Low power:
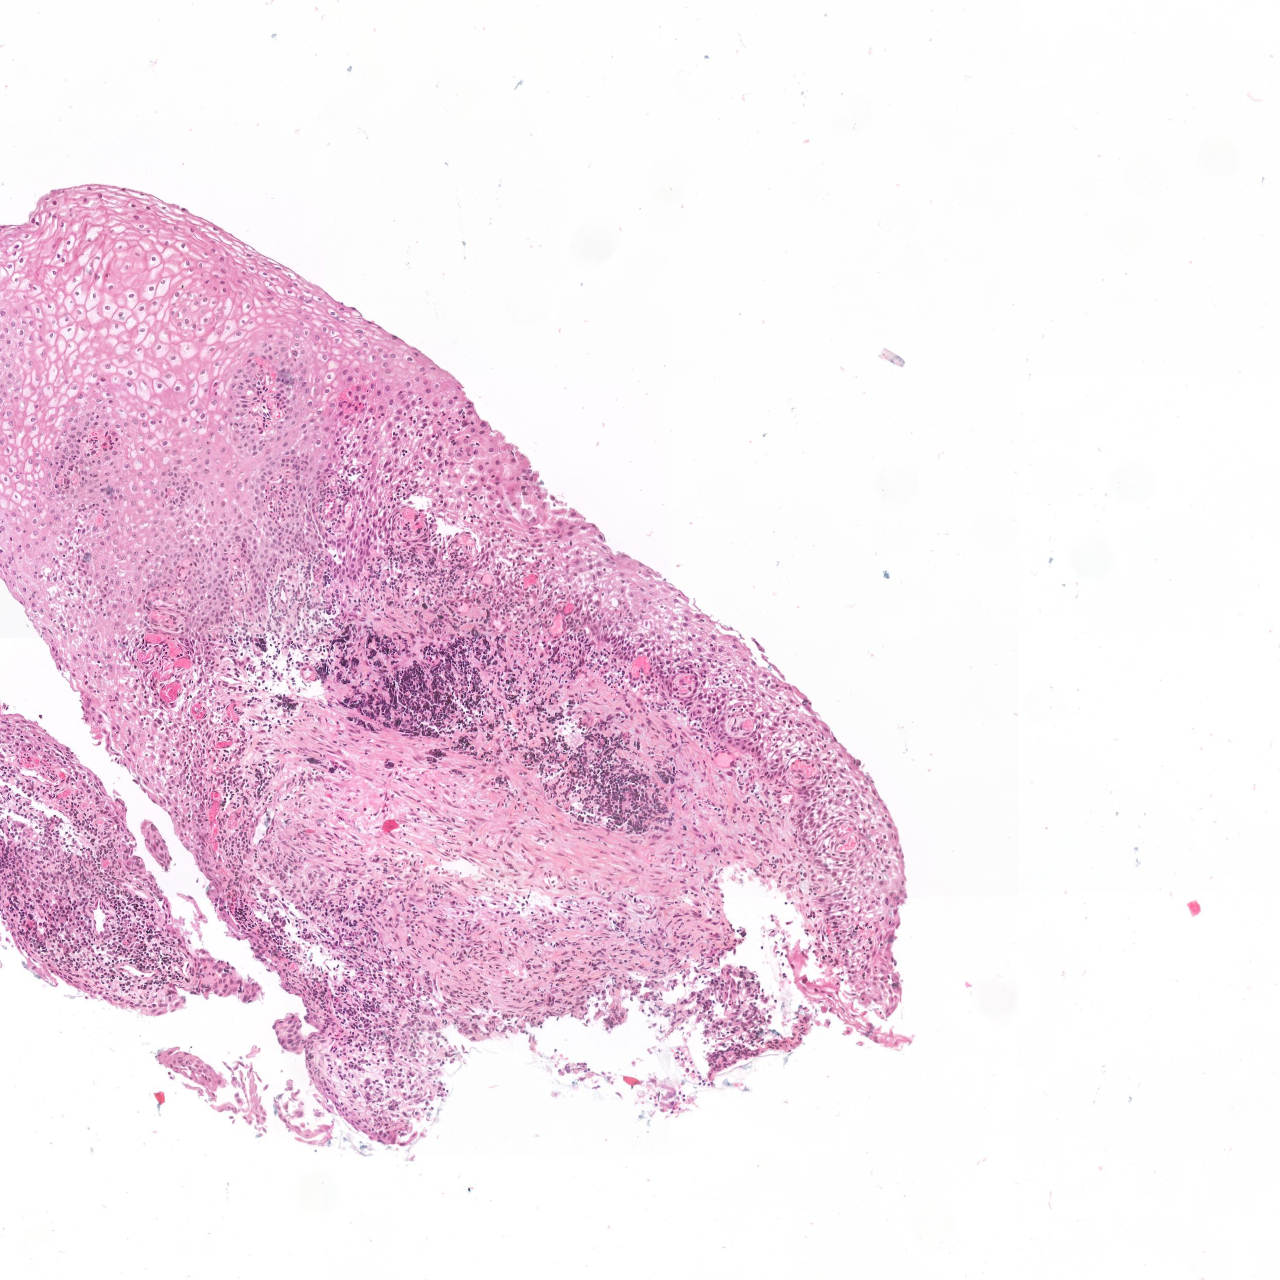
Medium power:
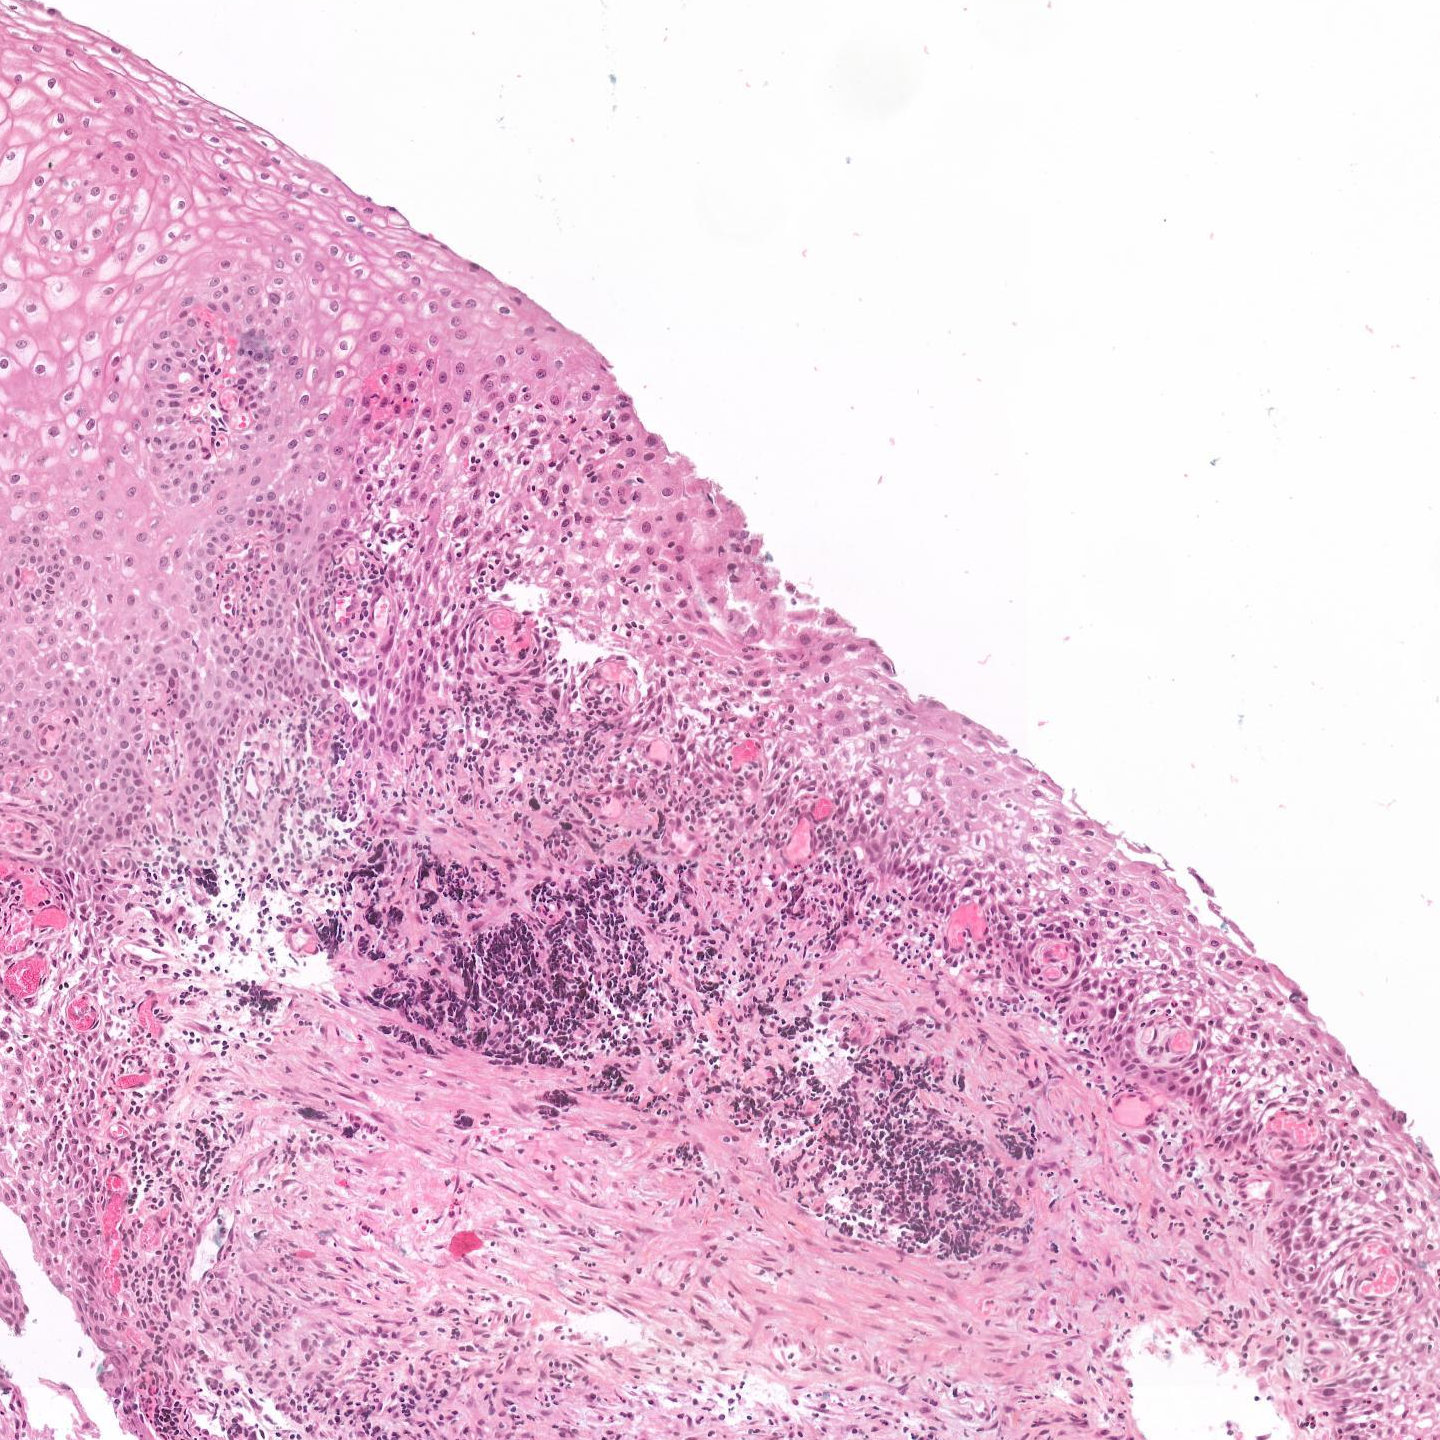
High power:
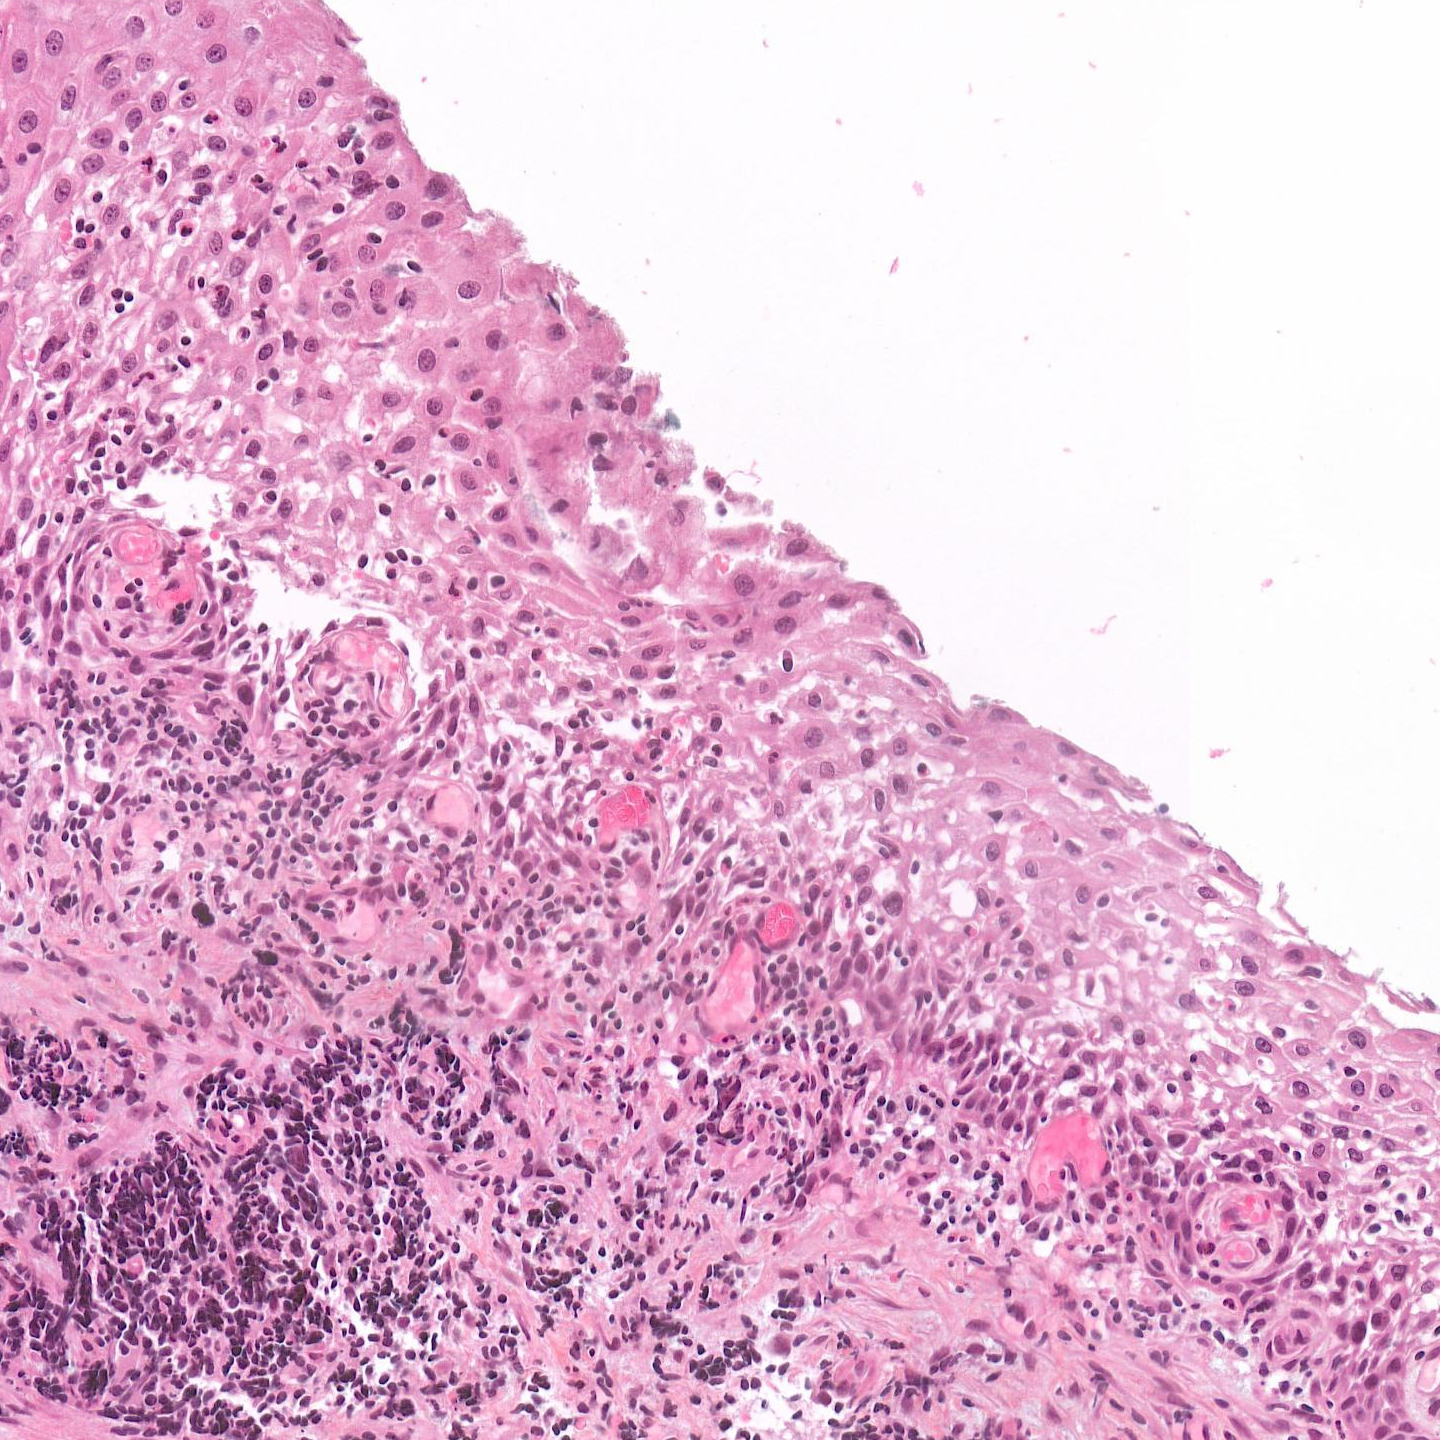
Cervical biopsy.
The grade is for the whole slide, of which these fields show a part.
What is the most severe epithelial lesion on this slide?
Benign.